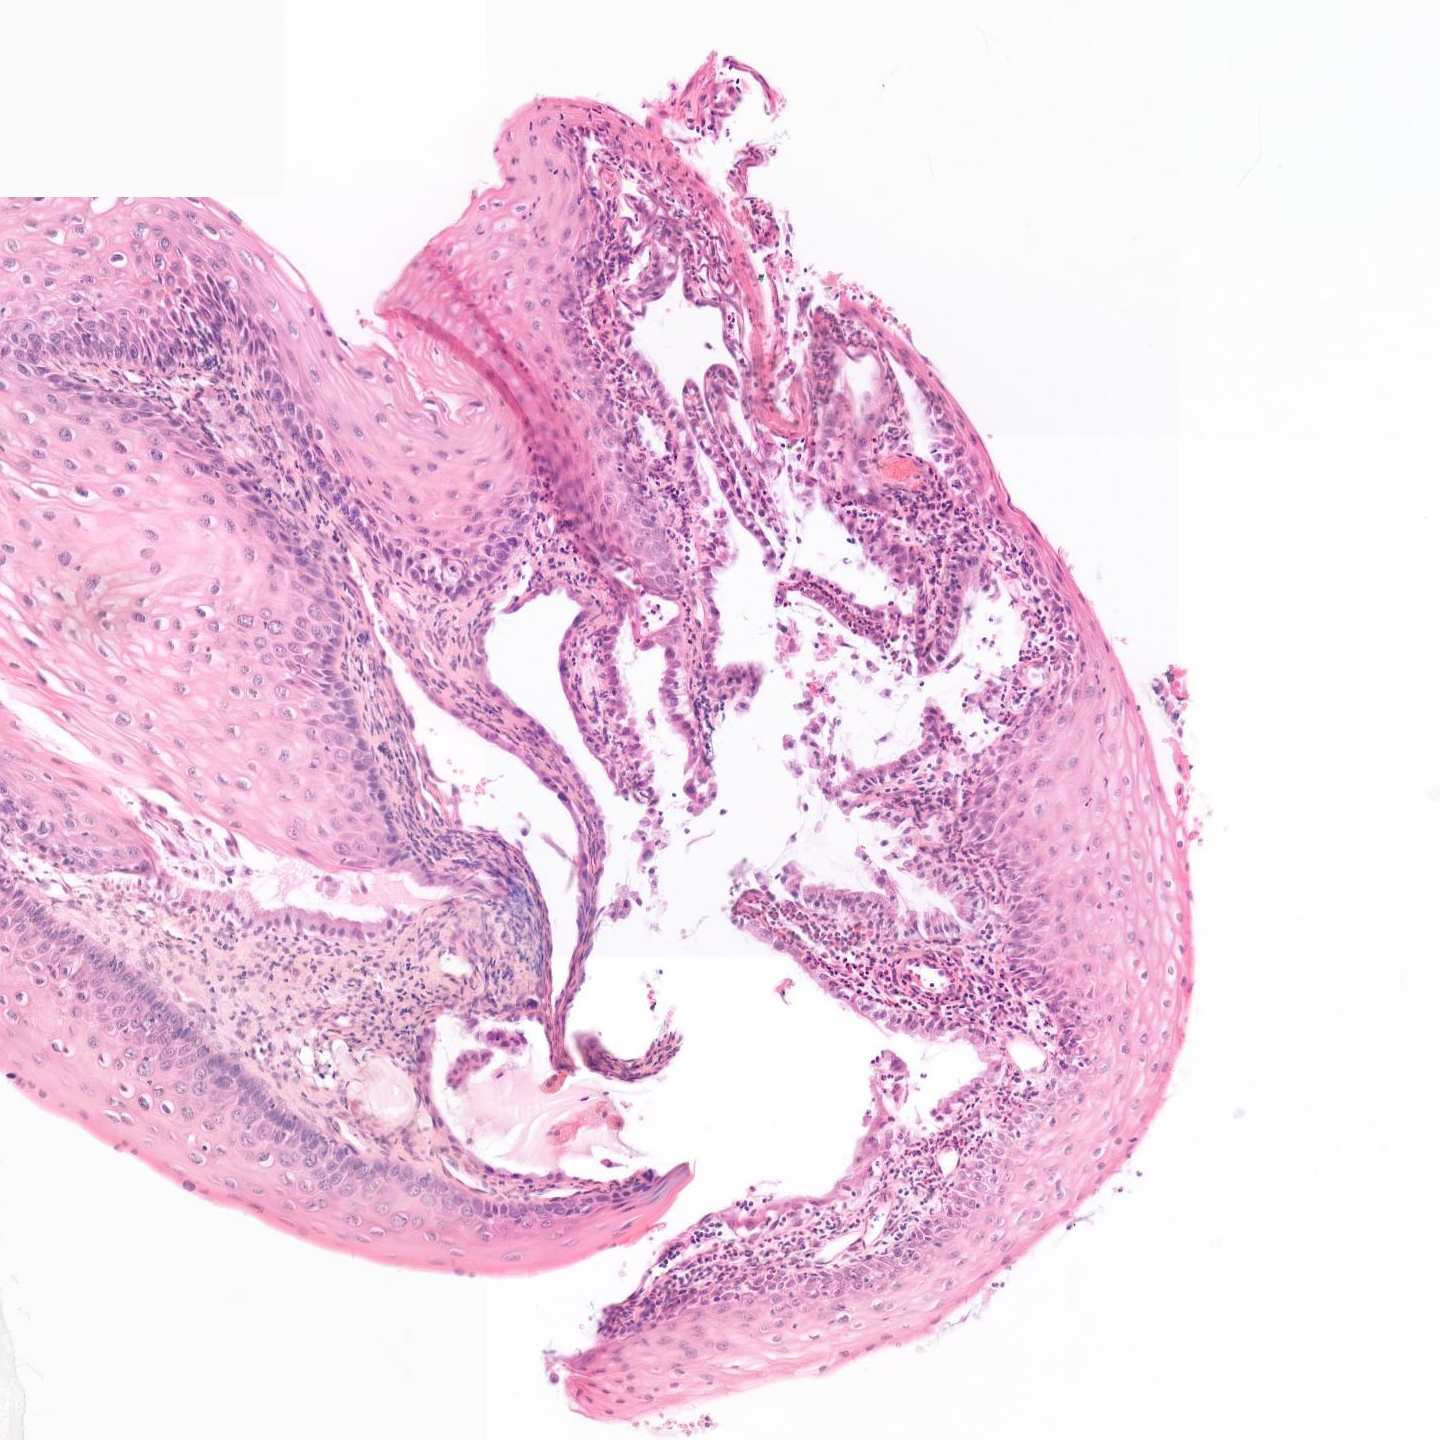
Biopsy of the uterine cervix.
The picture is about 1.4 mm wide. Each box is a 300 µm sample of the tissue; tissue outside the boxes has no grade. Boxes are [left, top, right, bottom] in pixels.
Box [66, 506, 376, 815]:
Benign.
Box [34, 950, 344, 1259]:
Benign.
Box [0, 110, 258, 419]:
Benign.
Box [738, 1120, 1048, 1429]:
Benign.
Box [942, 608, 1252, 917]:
Benign.